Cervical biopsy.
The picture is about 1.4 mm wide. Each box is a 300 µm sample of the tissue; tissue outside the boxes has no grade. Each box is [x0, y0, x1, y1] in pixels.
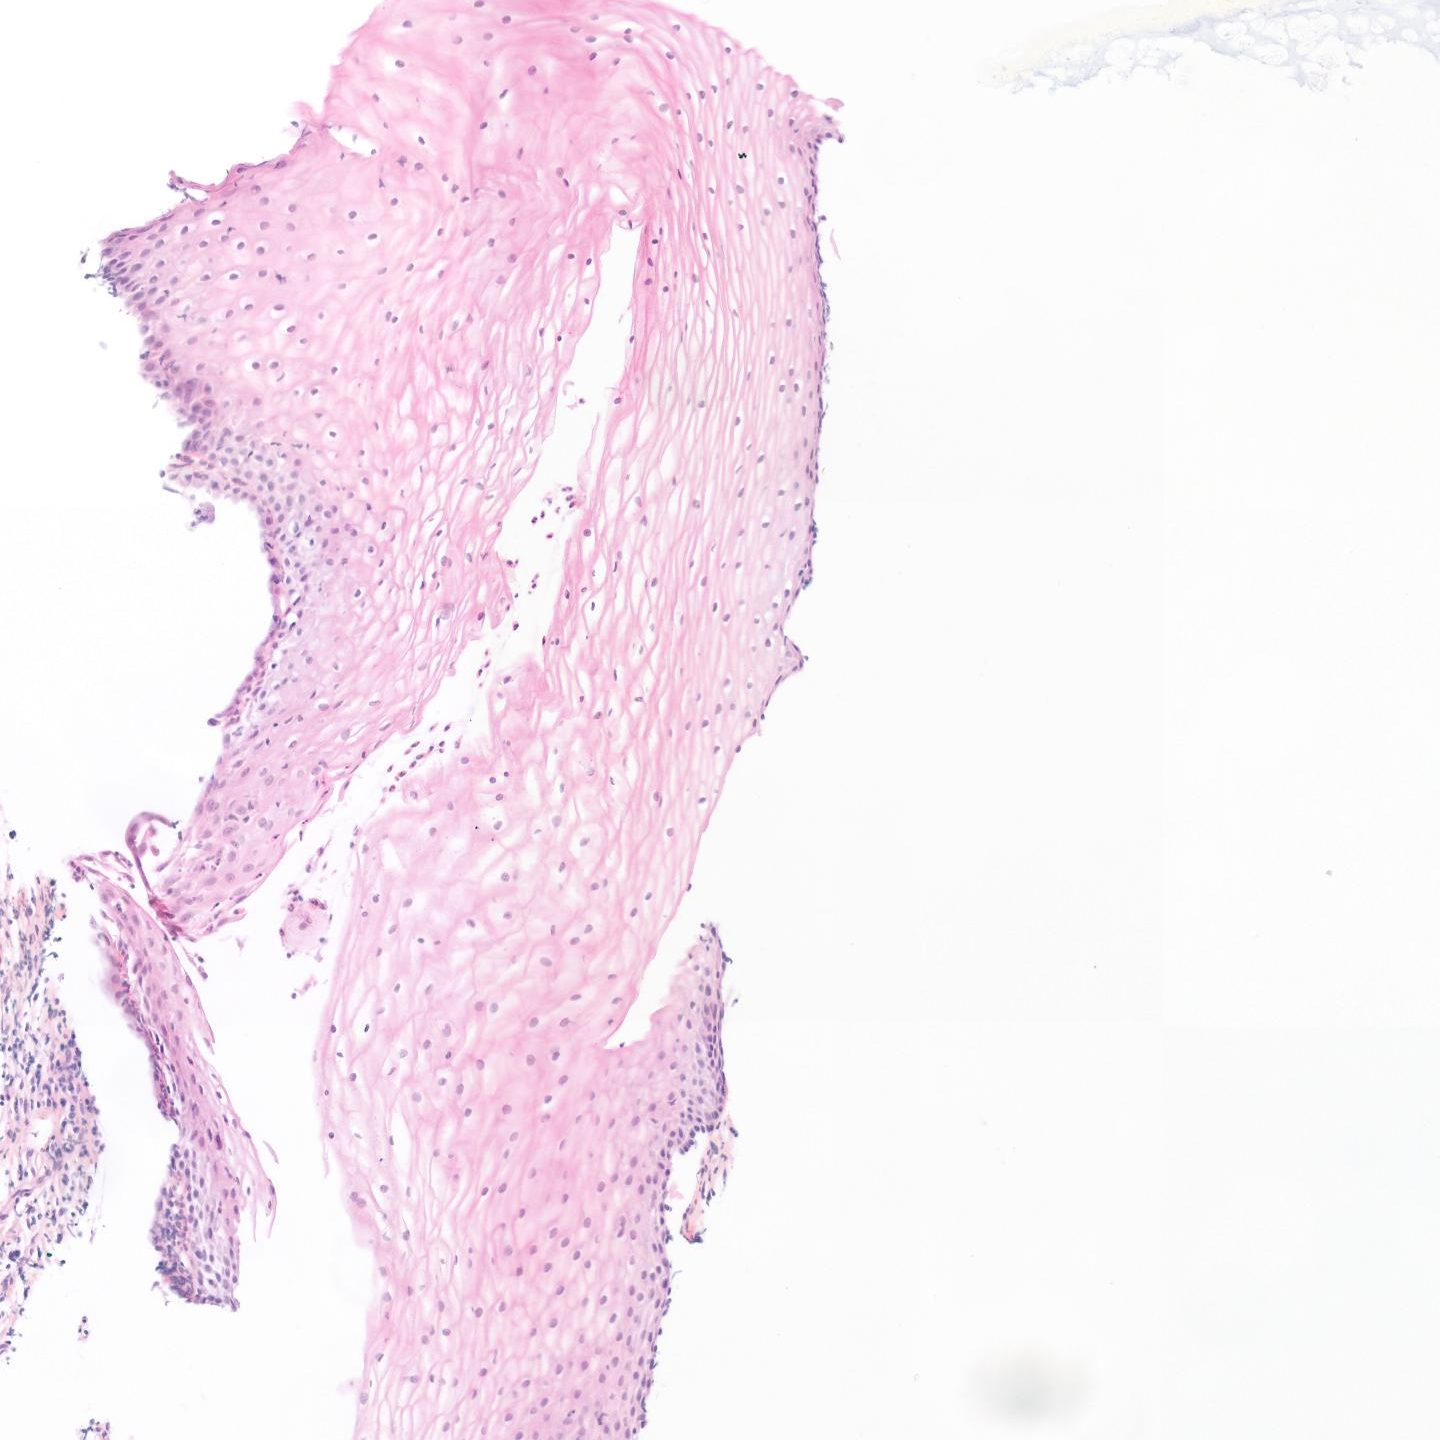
Benign: [43, 198, 353, 507]; [666, 288, 976, 598]; [218, 797, 528, 1107]; [512, 1124, 822, 1434]